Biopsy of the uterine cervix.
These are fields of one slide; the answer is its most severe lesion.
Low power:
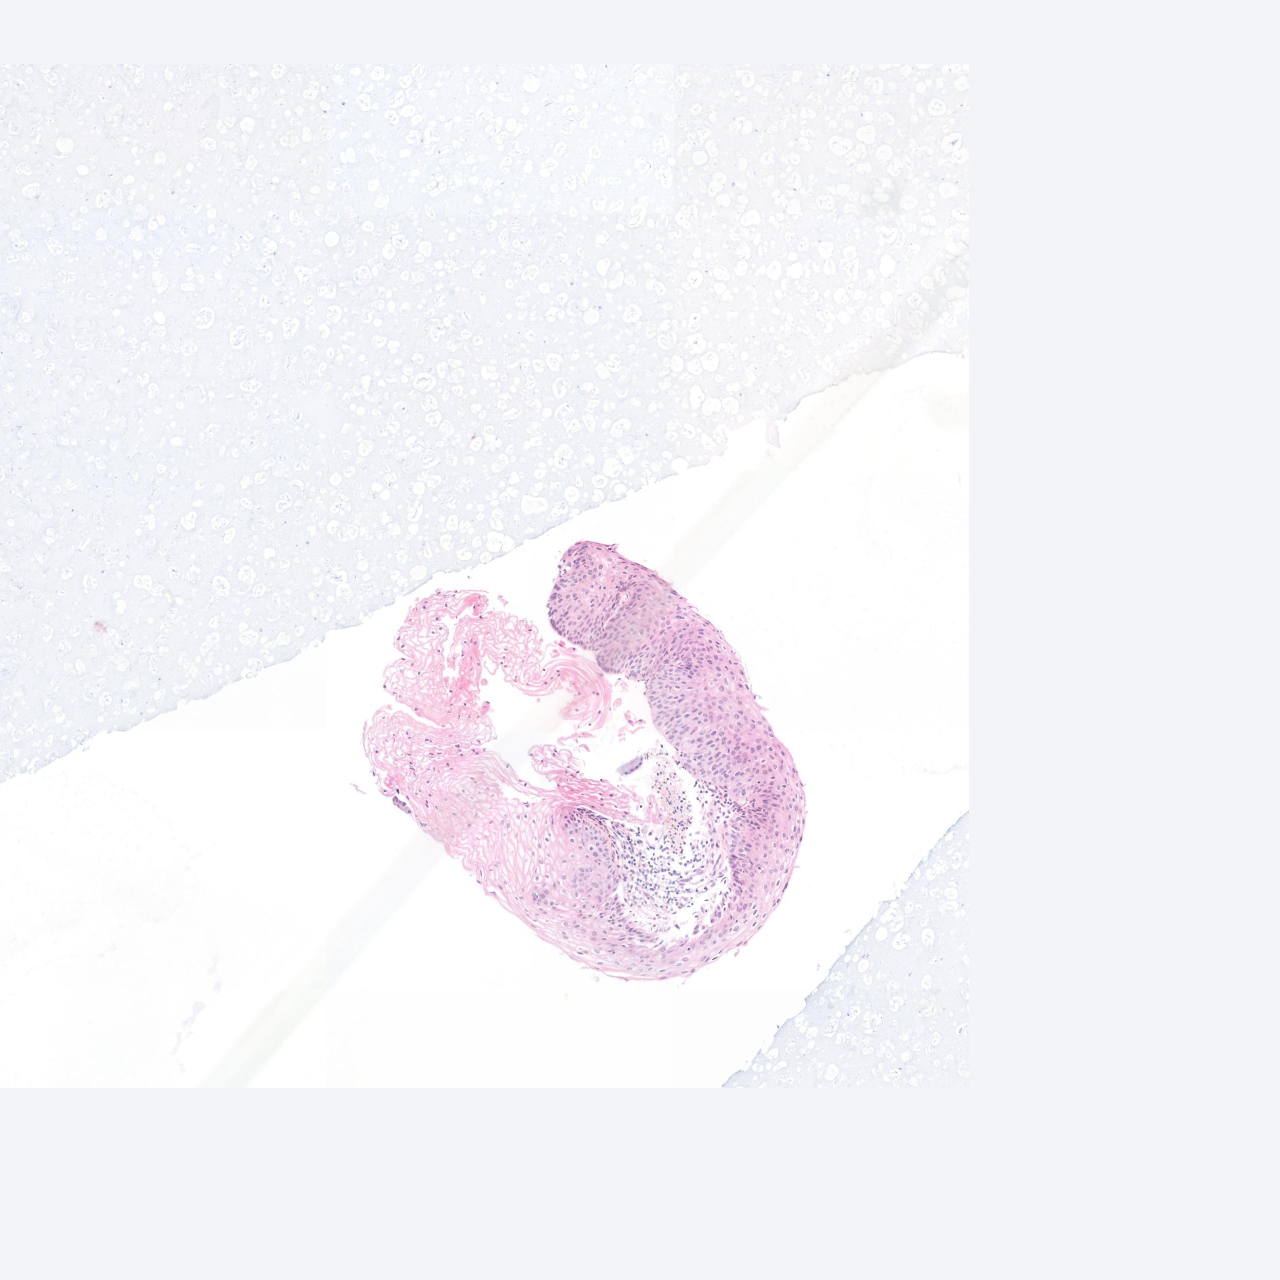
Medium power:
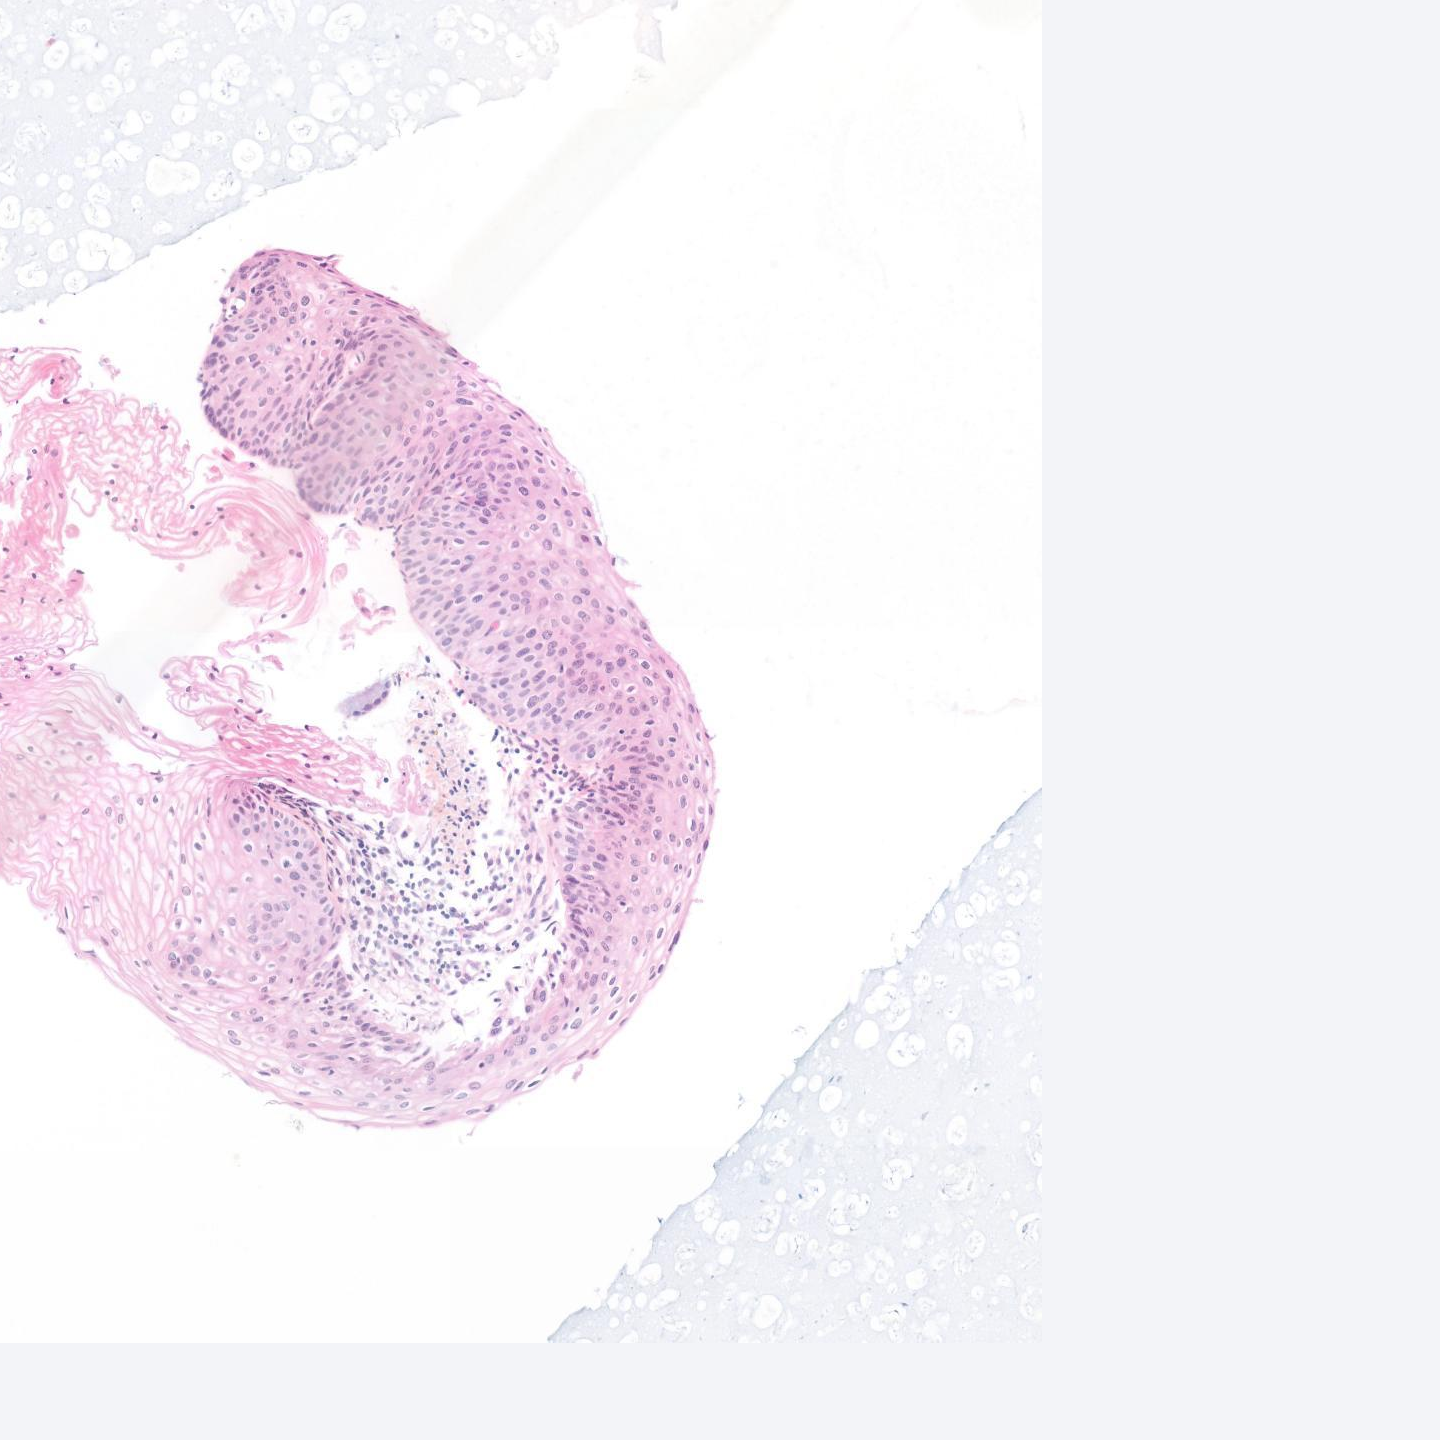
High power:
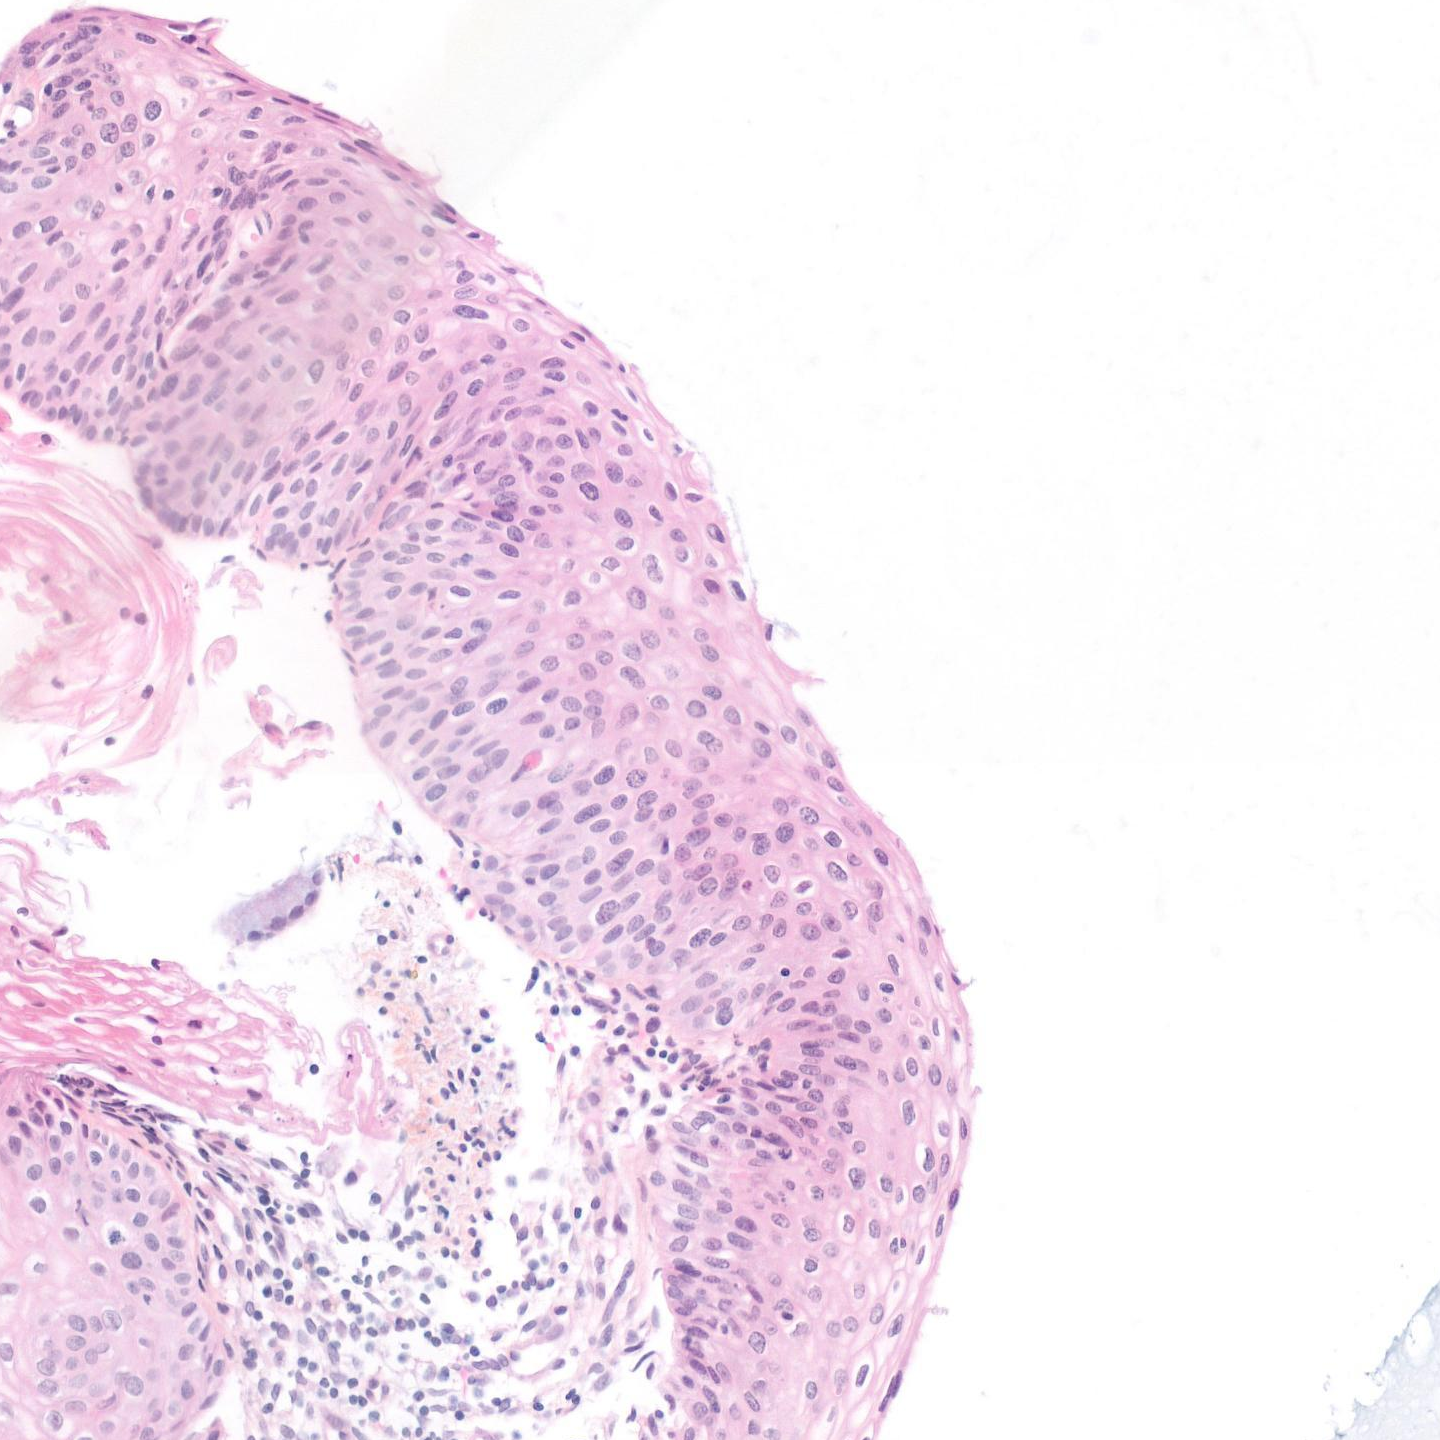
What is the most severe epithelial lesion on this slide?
LSIL (low-grade squamous intraepithelial lesion).